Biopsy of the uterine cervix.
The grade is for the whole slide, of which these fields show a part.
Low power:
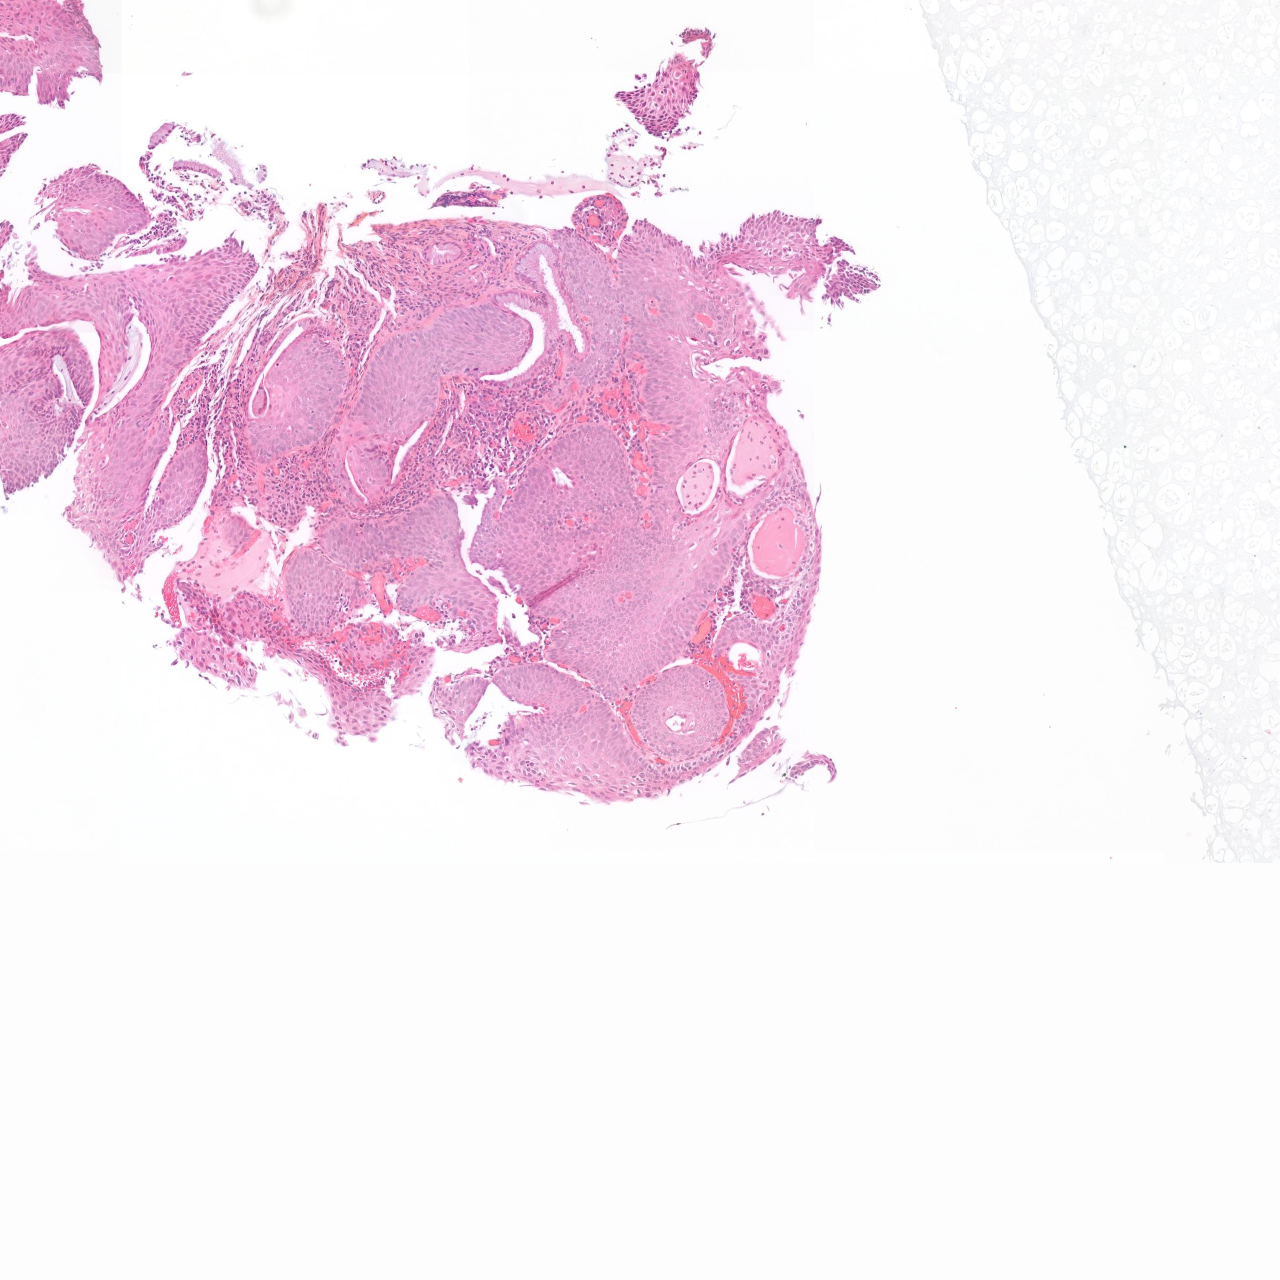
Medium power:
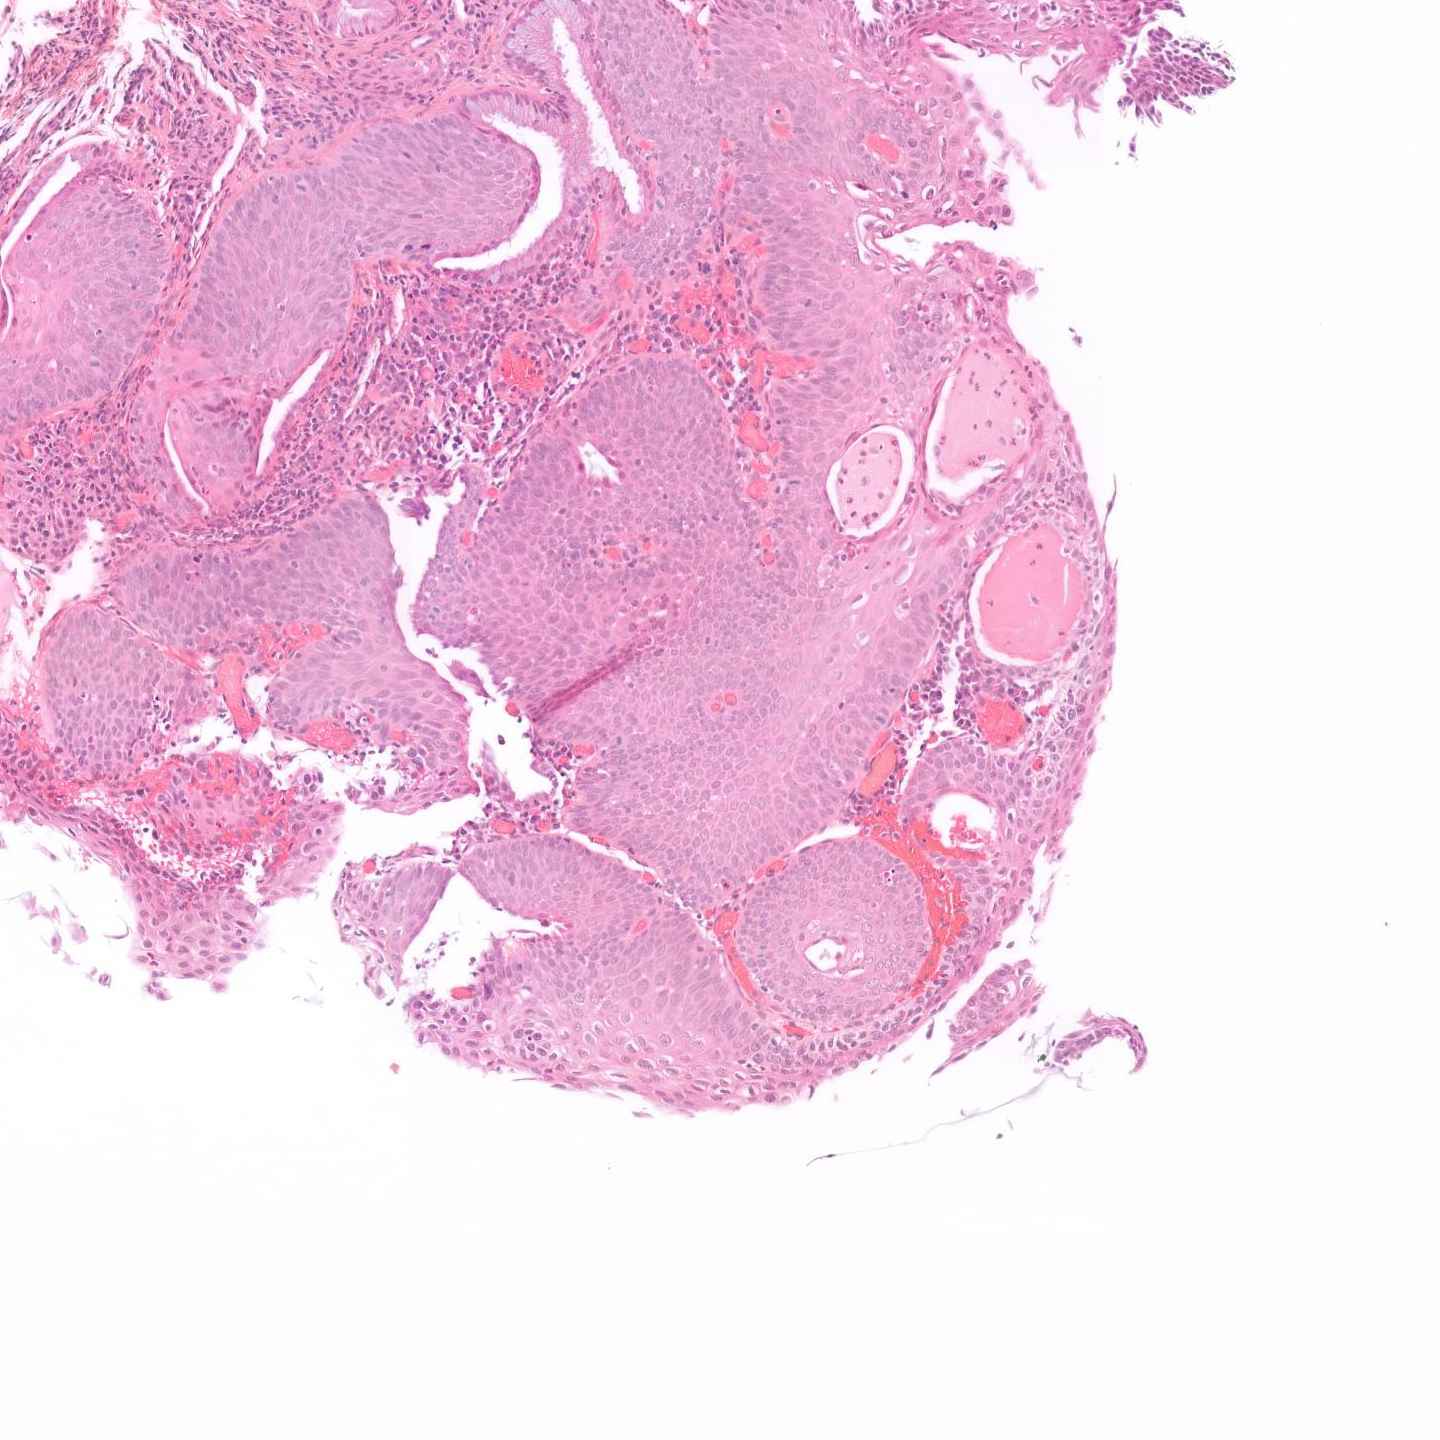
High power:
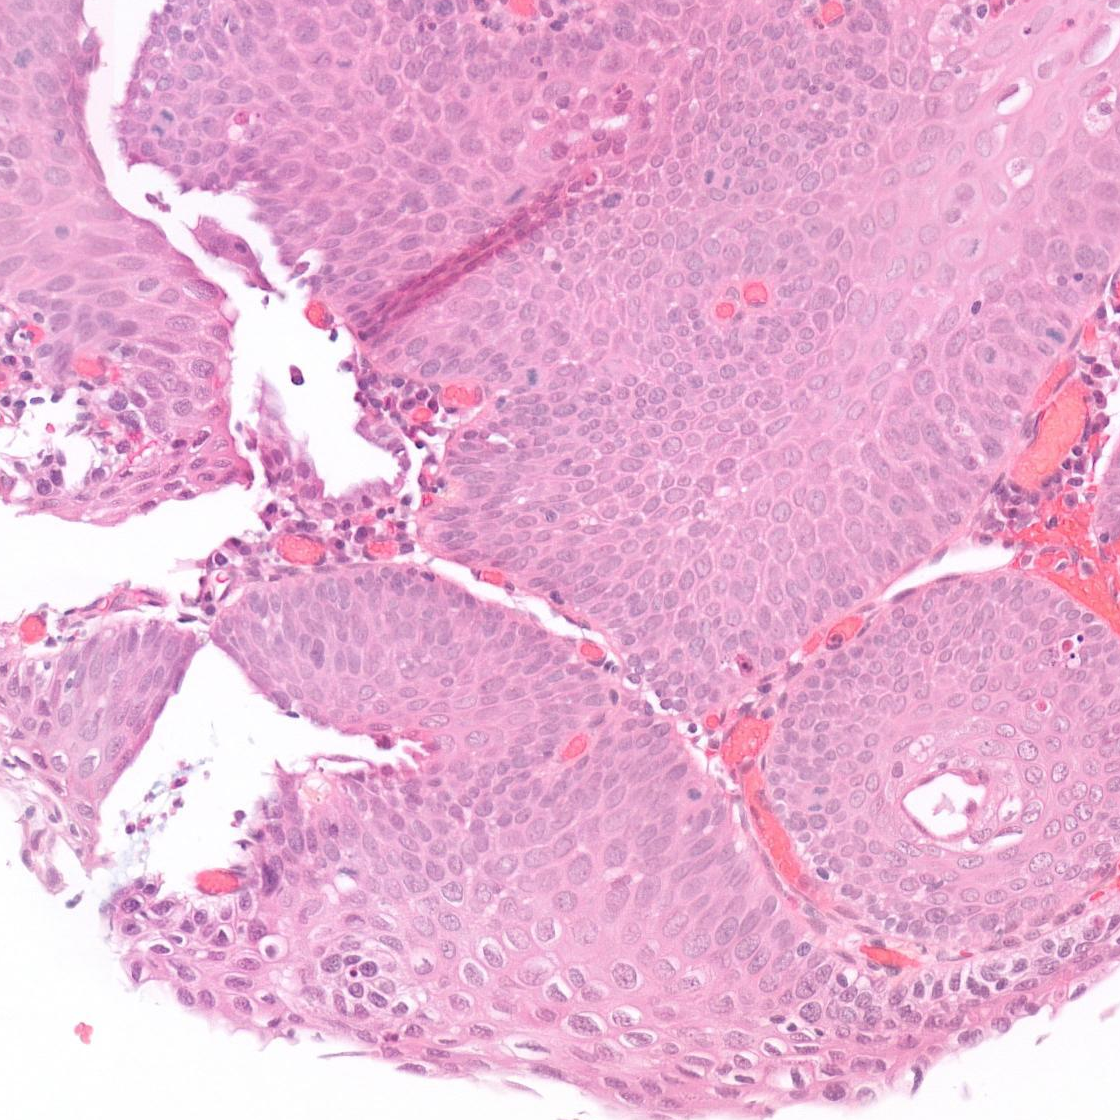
Most severe finding on the slide: HSIL (high-grade squamous intraepithelial lesion).